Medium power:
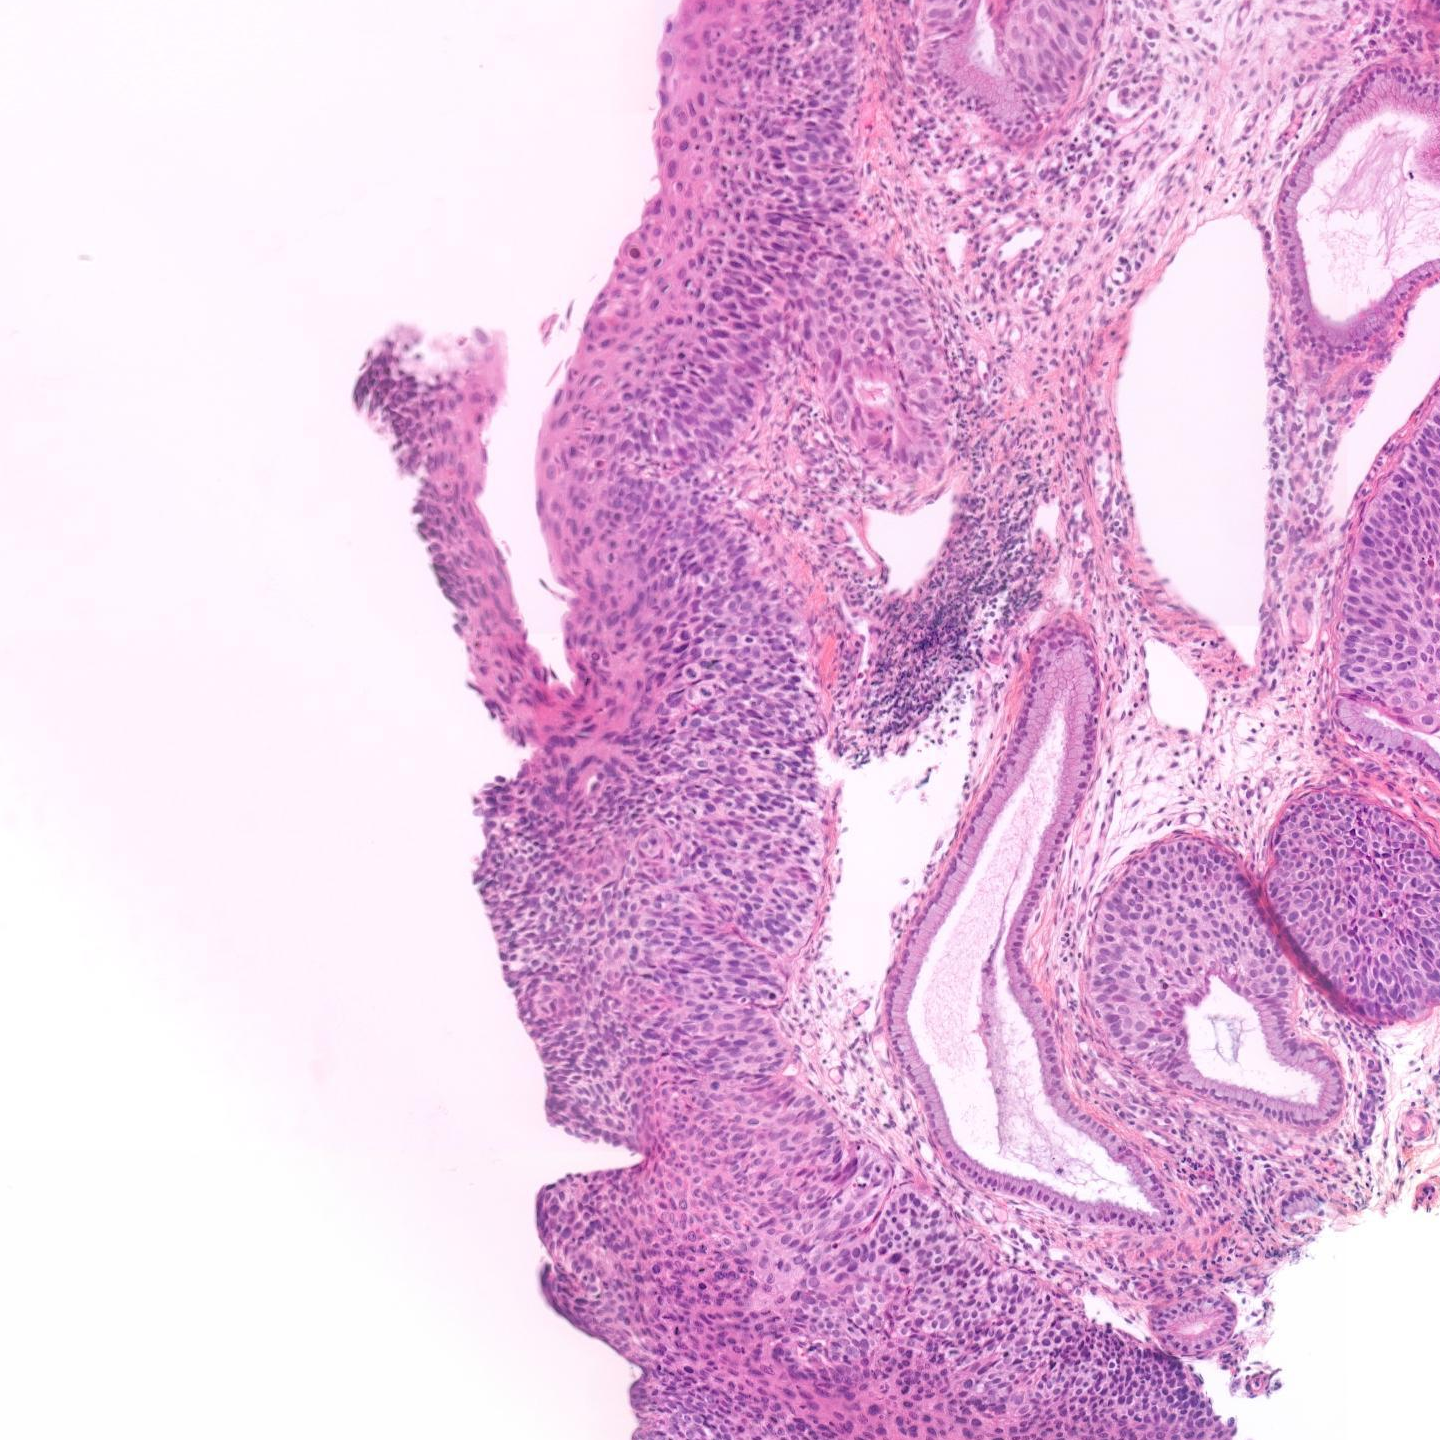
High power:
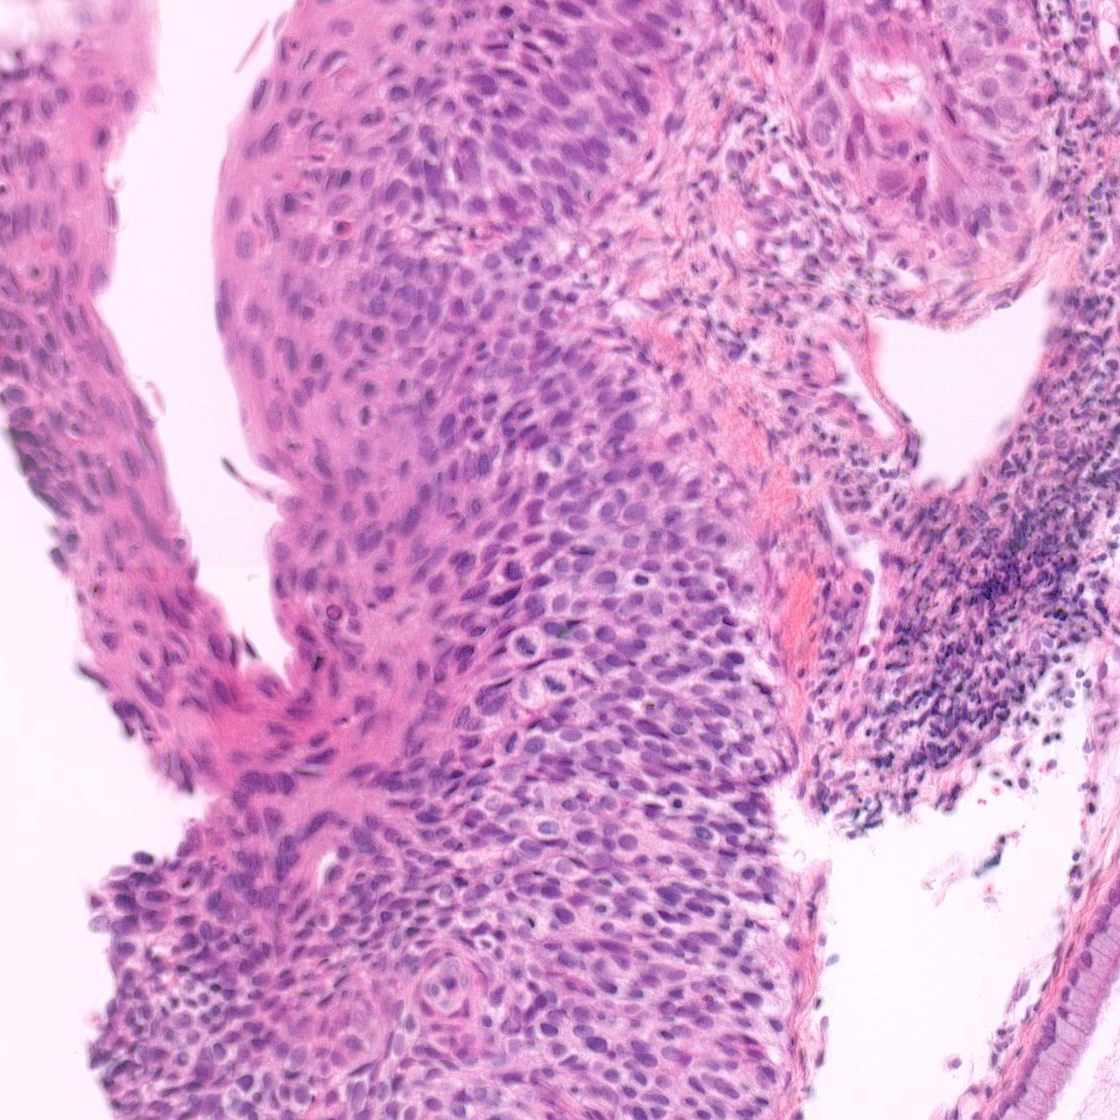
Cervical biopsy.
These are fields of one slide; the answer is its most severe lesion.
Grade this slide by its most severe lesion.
HSIL (high-grade squamous intraepithelial lesion).